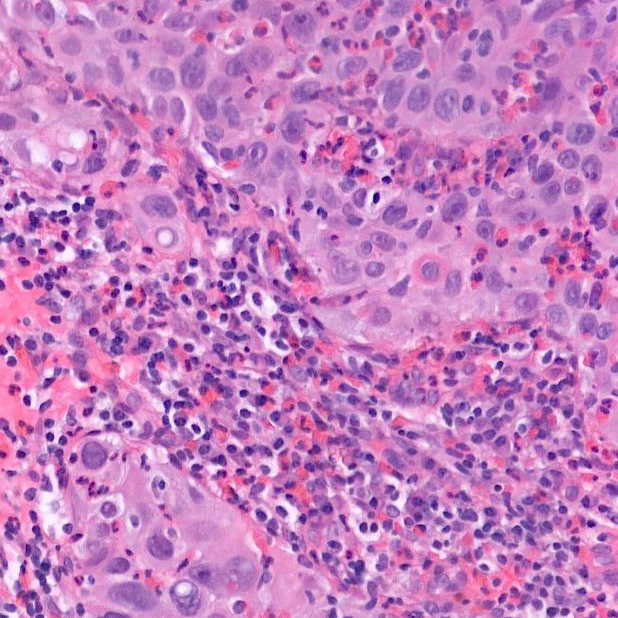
Biopsy of the uterine cervix.
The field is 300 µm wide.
Invasive squamous carcinoma.